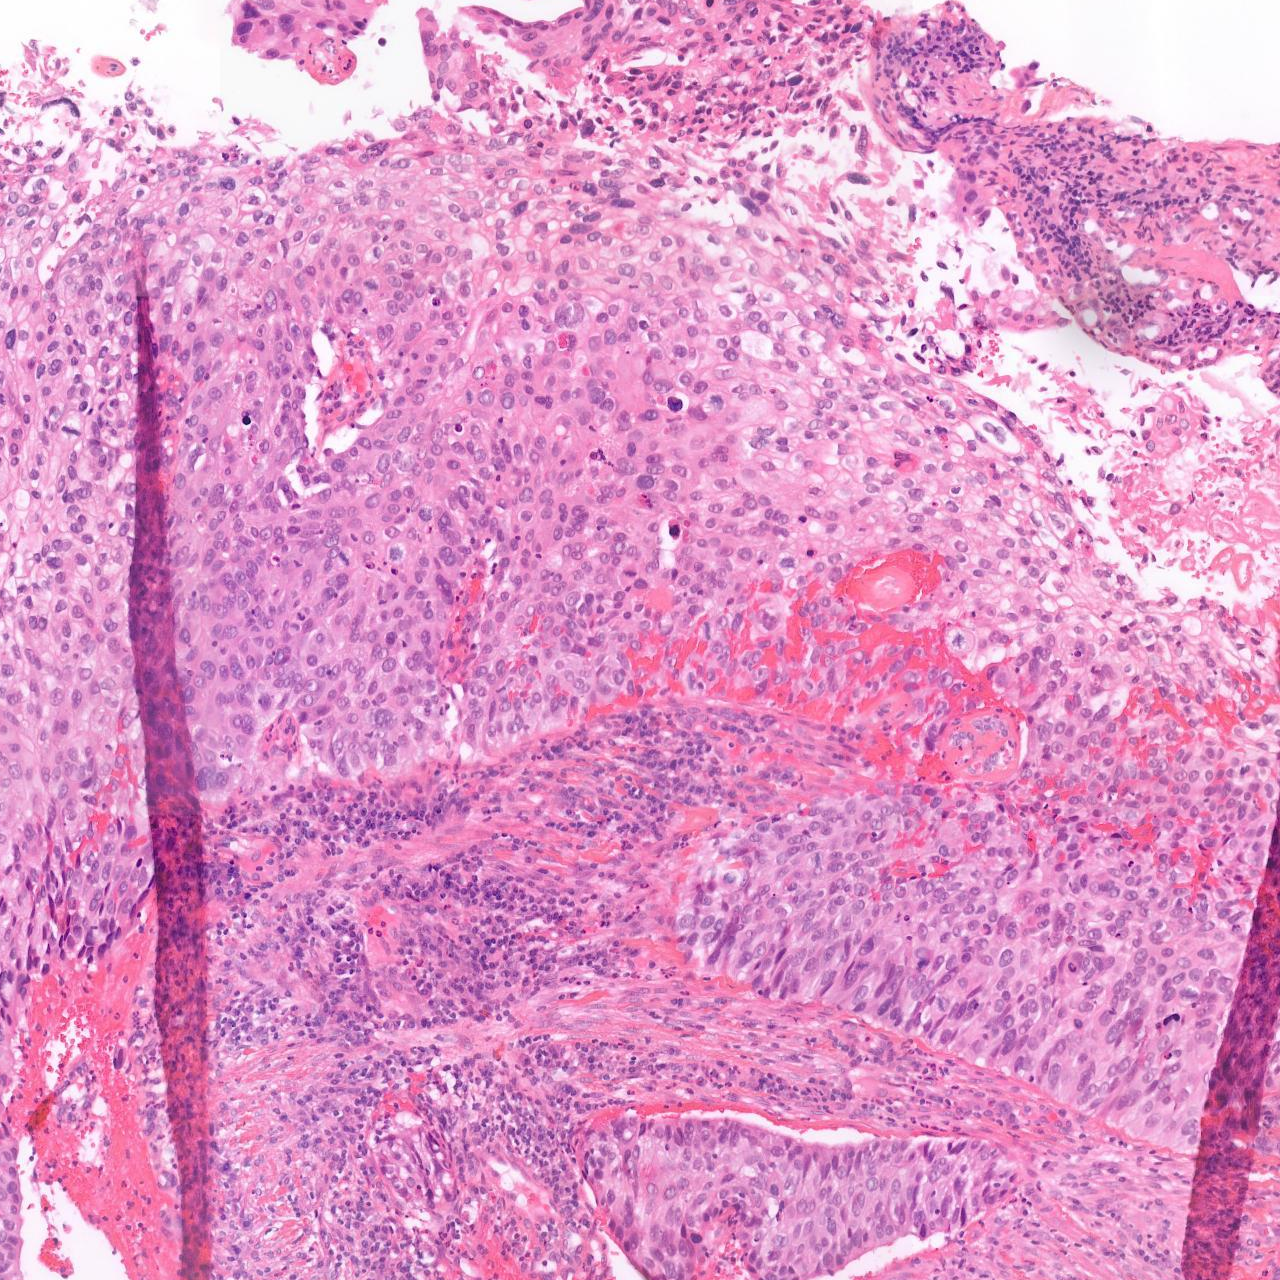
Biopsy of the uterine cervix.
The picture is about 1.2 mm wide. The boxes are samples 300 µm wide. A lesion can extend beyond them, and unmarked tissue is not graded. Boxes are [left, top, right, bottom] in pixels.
Invasive squamous carcinoma: [731, 614, 1040, 924]